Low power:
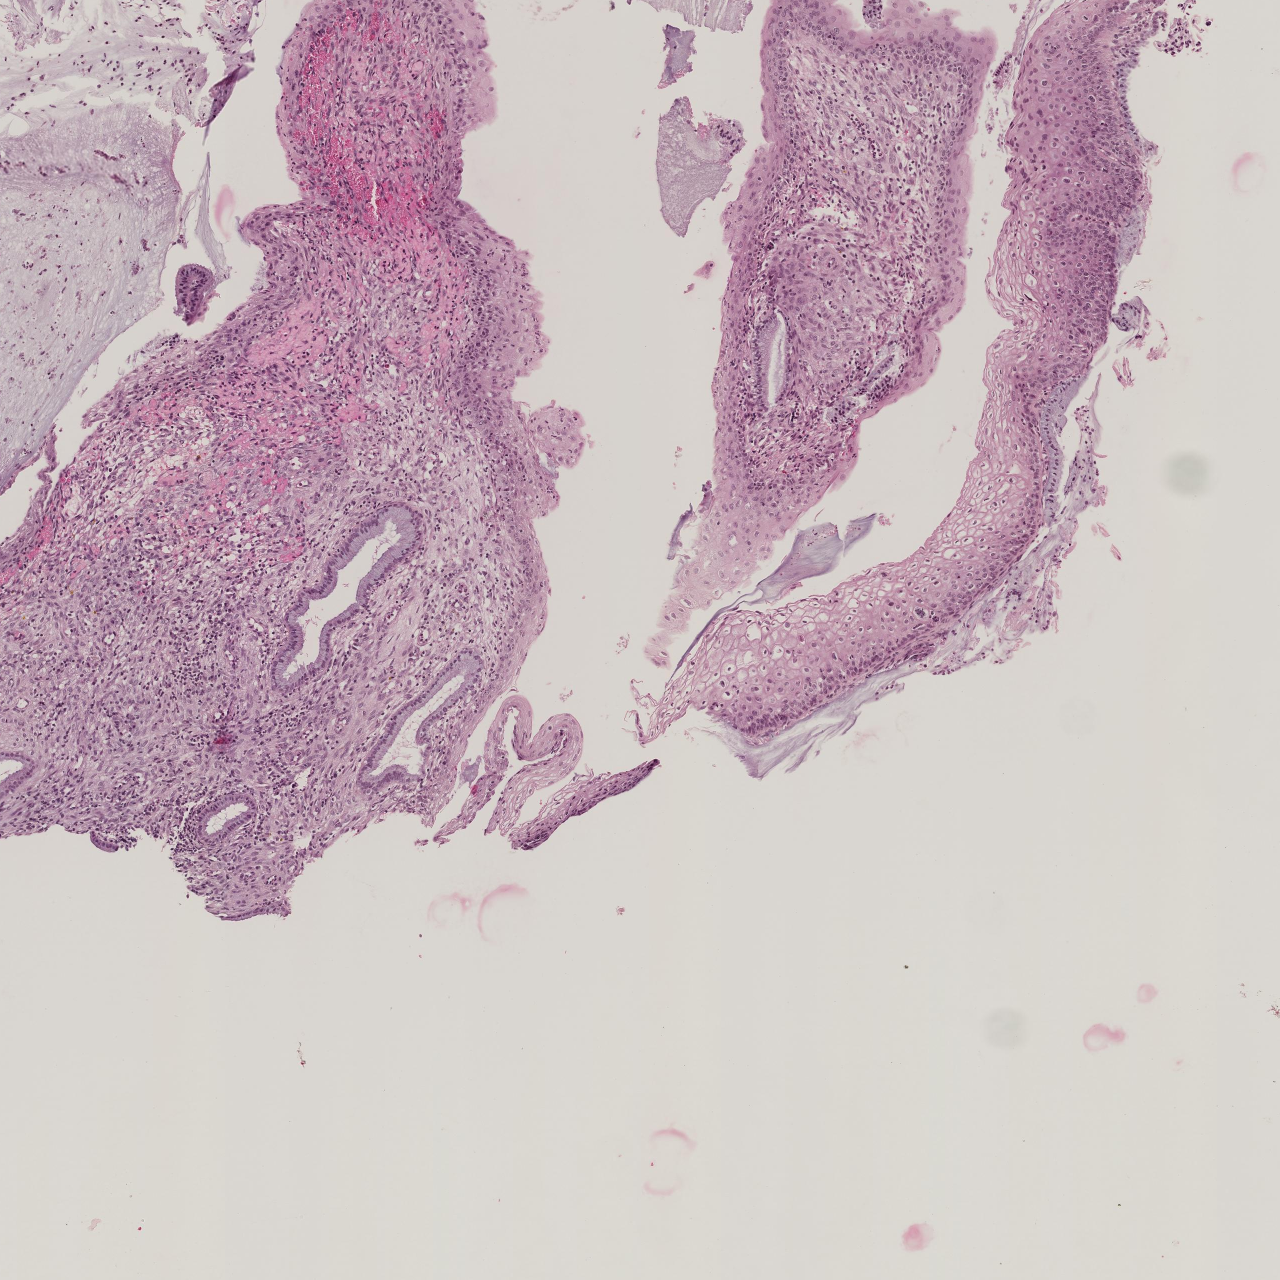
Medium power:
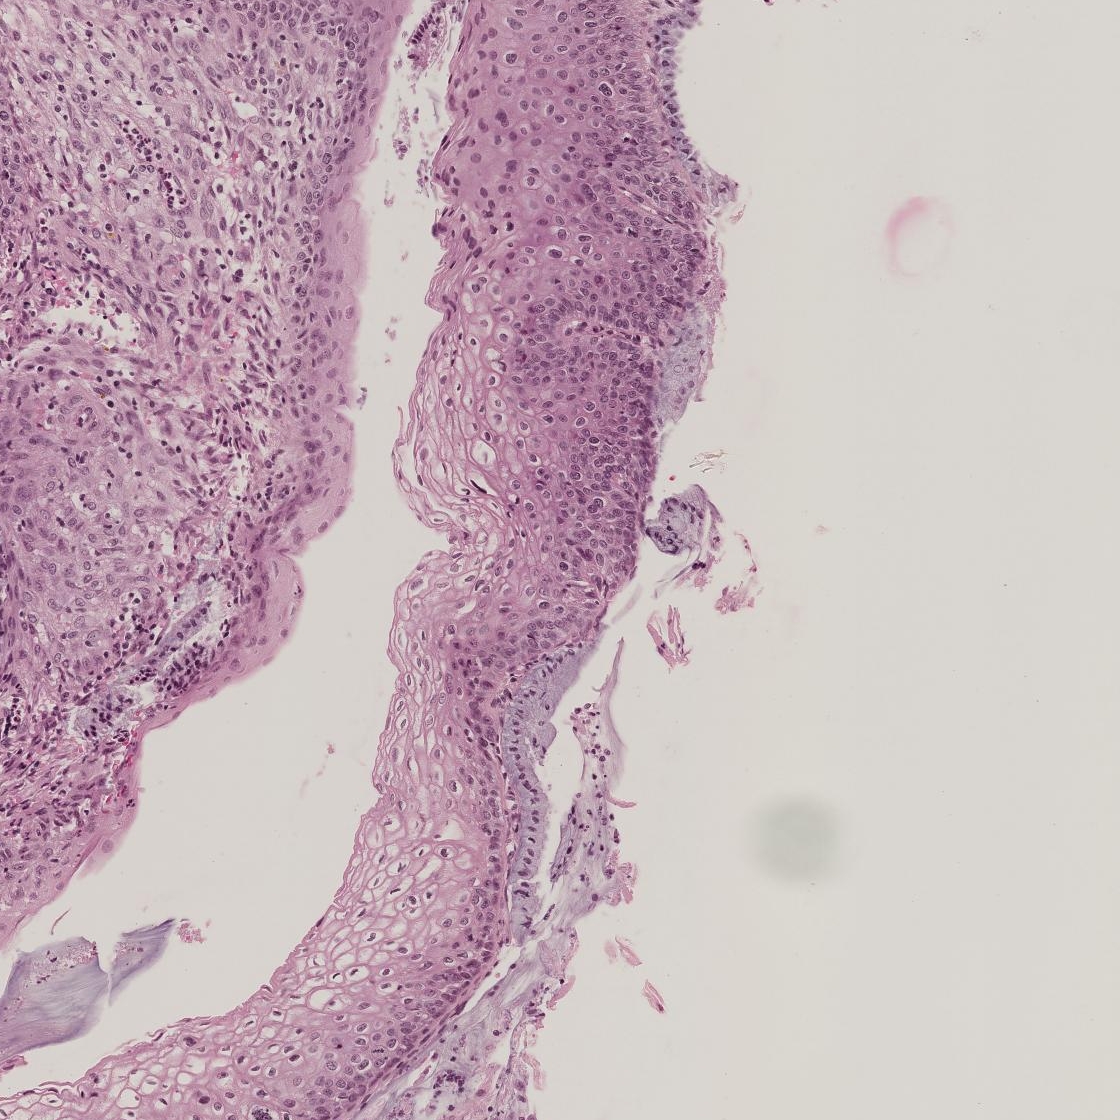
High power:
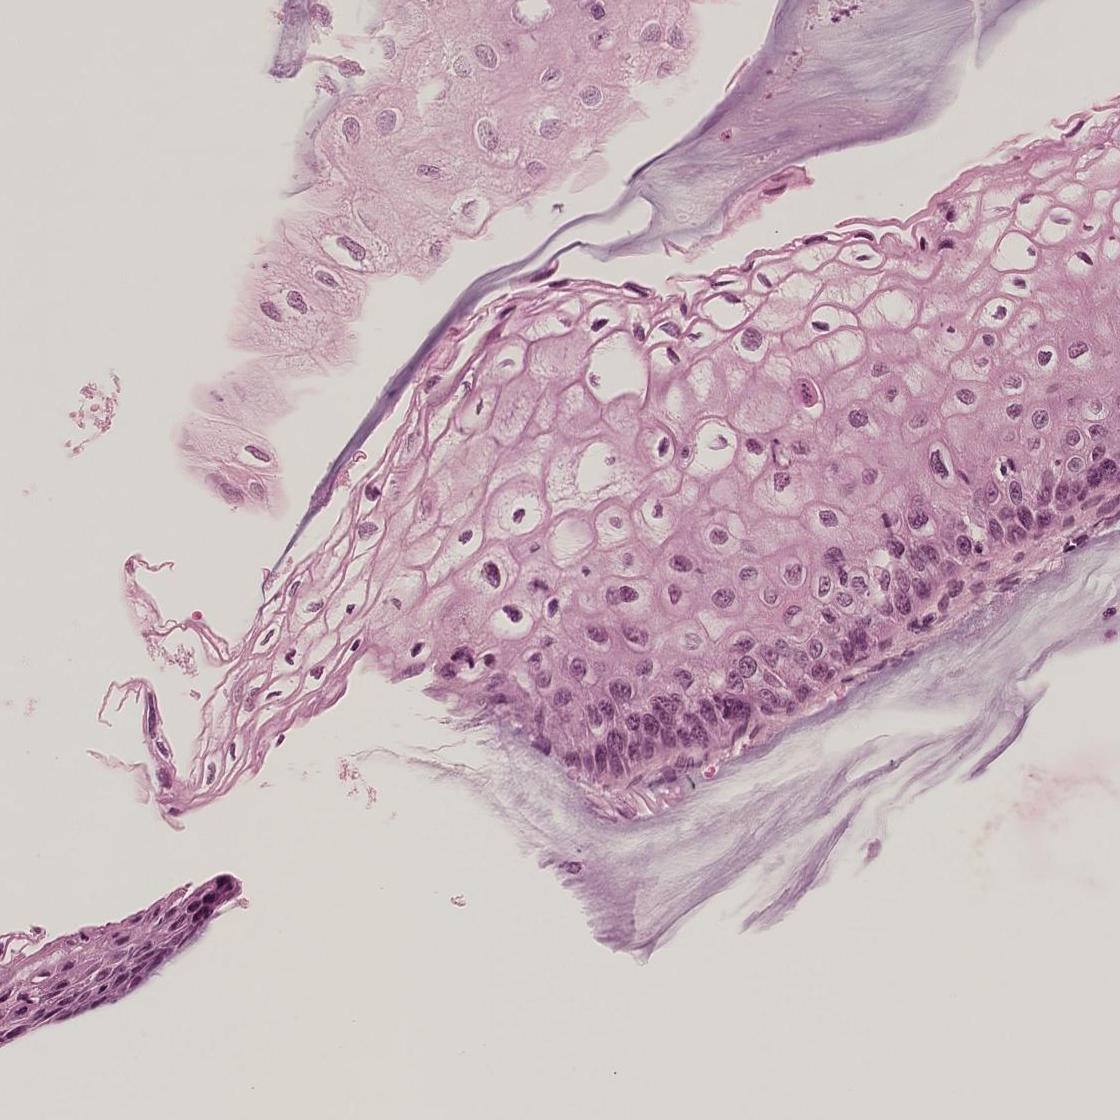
Cervical biopsy.
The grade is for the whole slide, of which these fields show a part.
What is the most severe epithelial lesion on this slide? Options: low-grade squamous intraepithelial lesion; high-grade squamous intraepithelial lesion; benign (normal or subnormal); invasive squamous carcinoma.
Low-grade squamous intraepithelial lesion.